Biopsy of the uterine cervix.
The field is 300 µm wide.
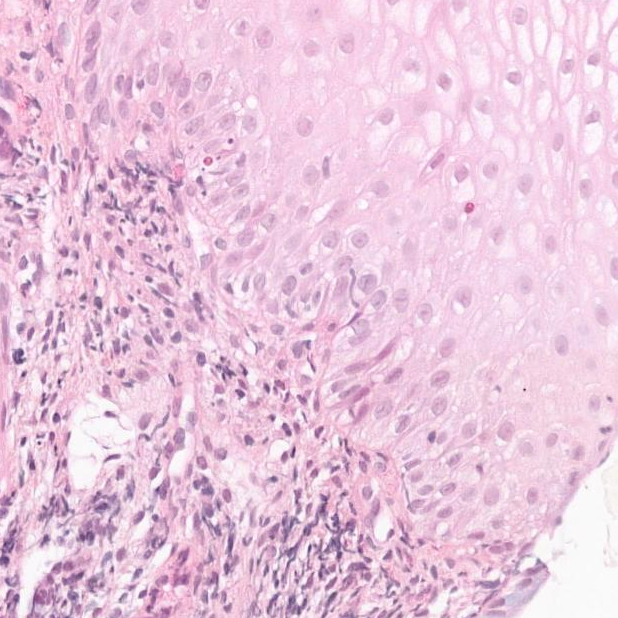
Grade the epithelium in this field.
Benign.